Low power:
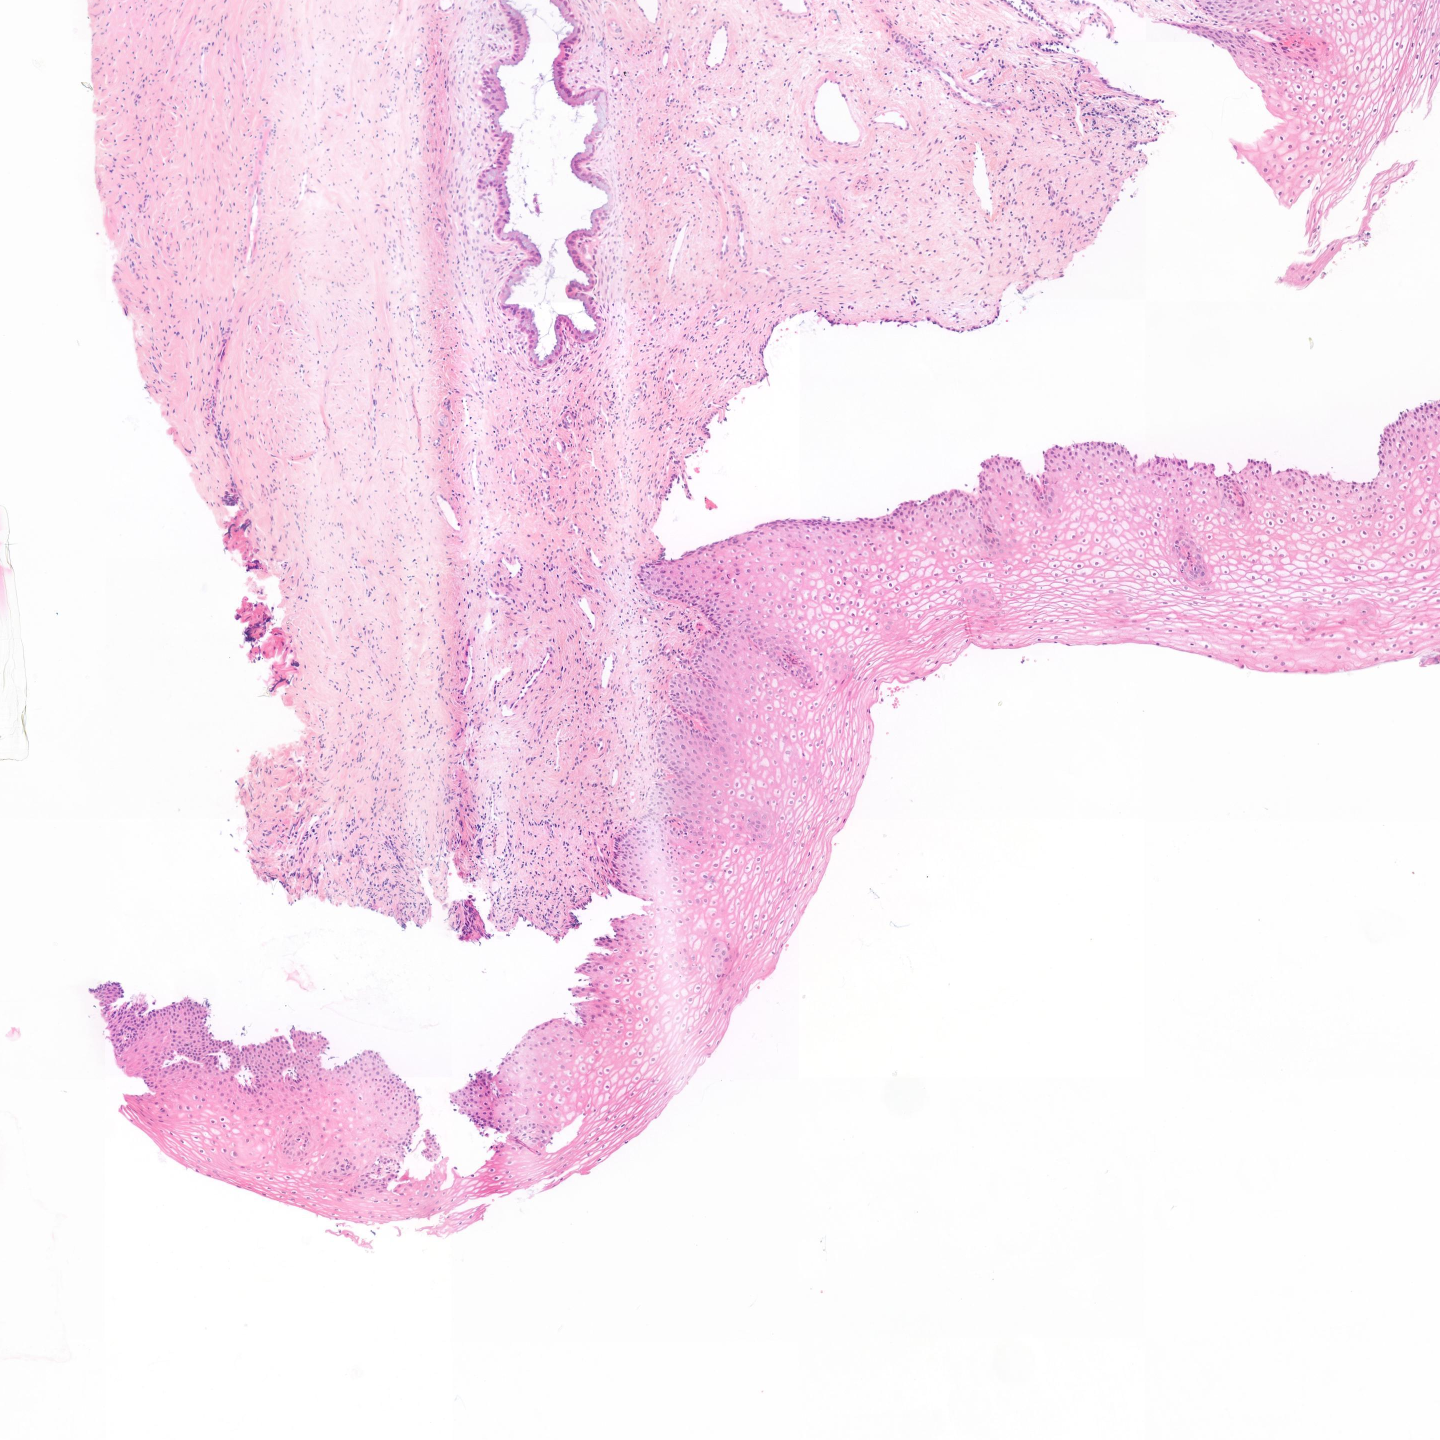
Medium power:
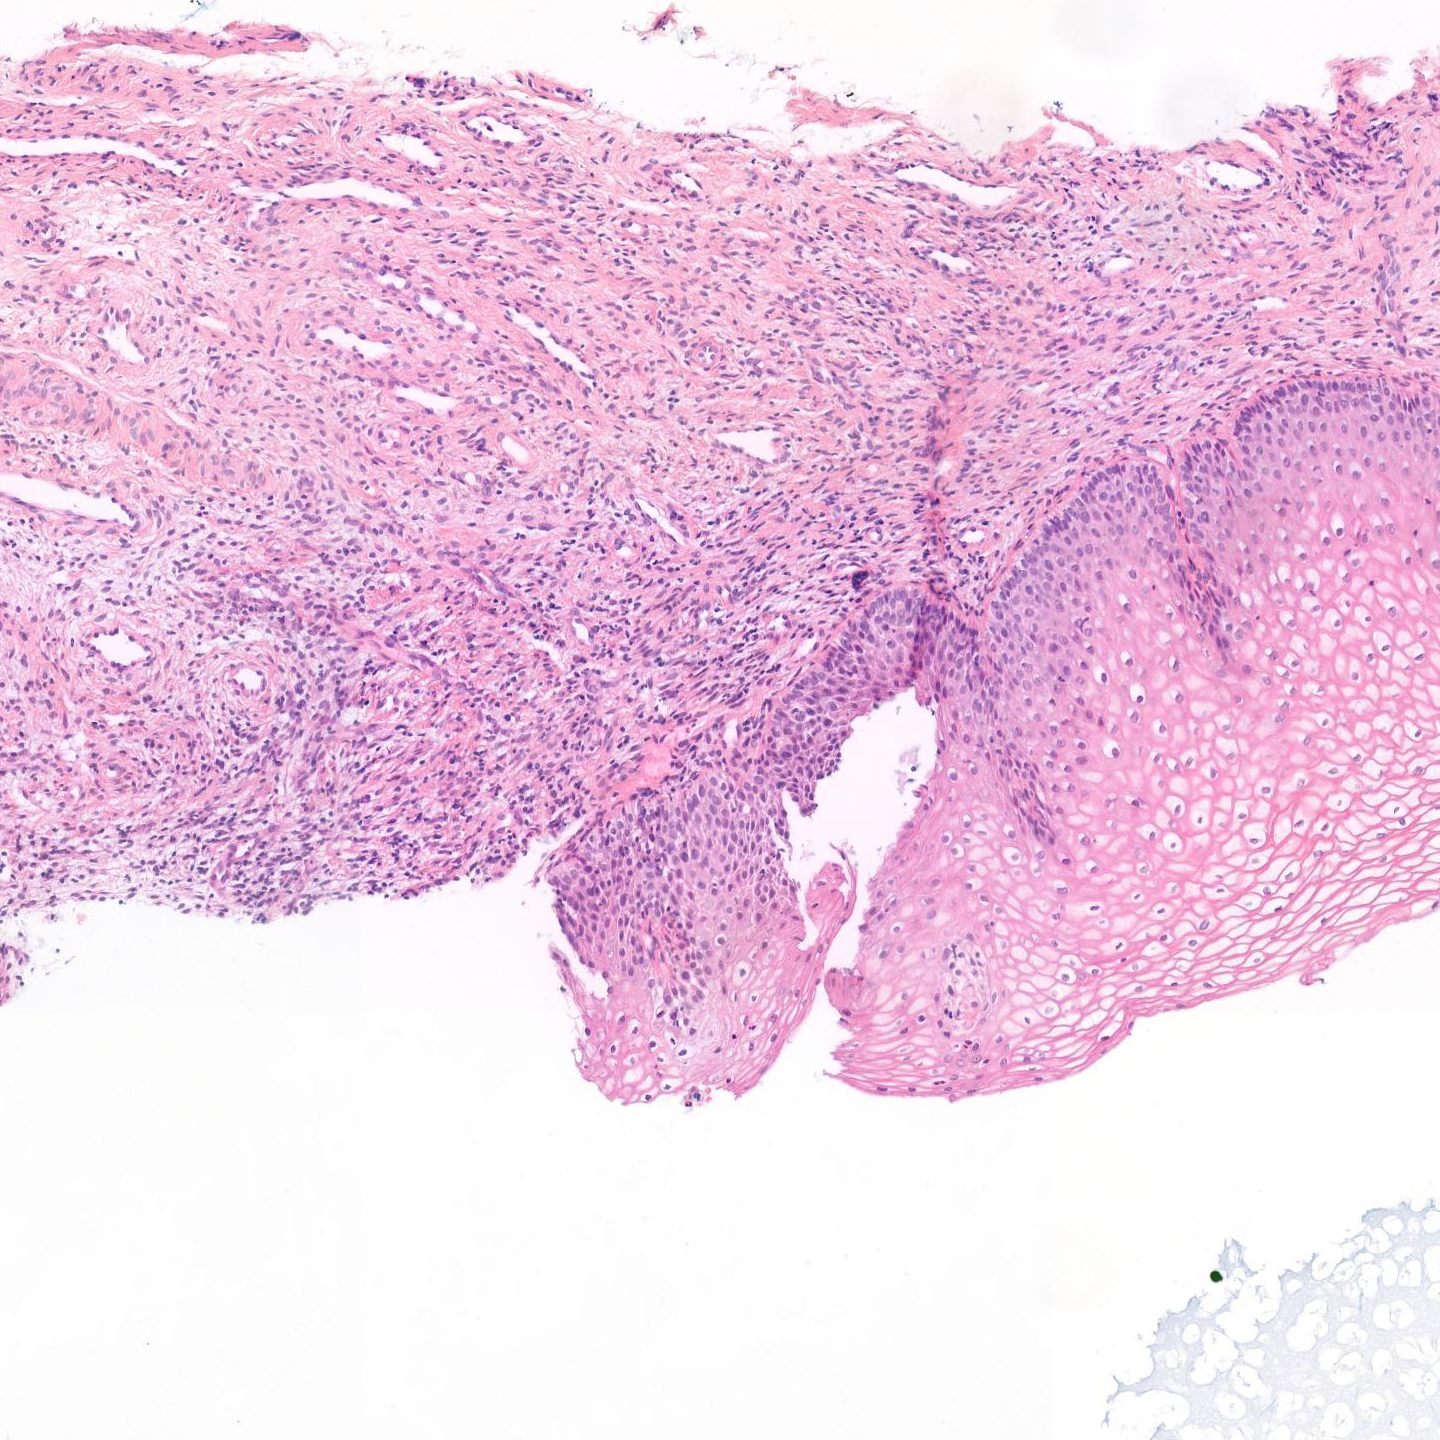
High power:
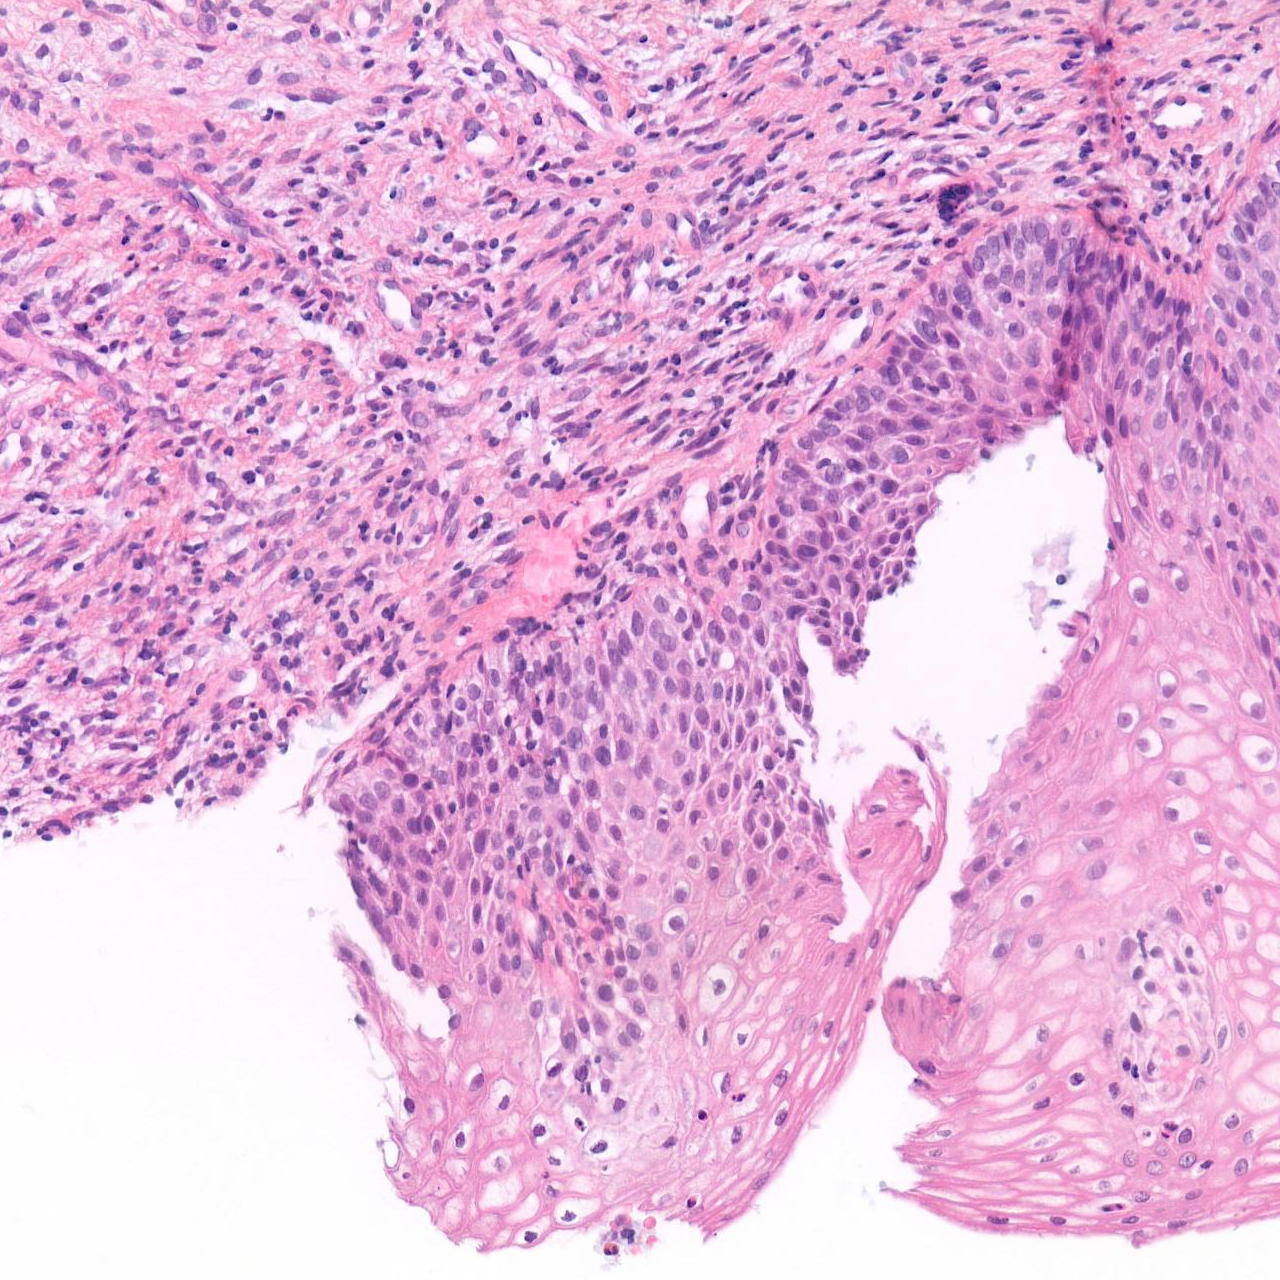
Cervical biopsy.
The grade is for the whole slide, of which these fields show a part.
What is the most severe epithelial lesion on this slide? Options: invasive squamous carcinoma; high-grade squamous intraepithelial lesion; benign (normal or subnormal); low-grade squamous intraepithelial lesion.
Low-grade squamous intraepithelial lesion.